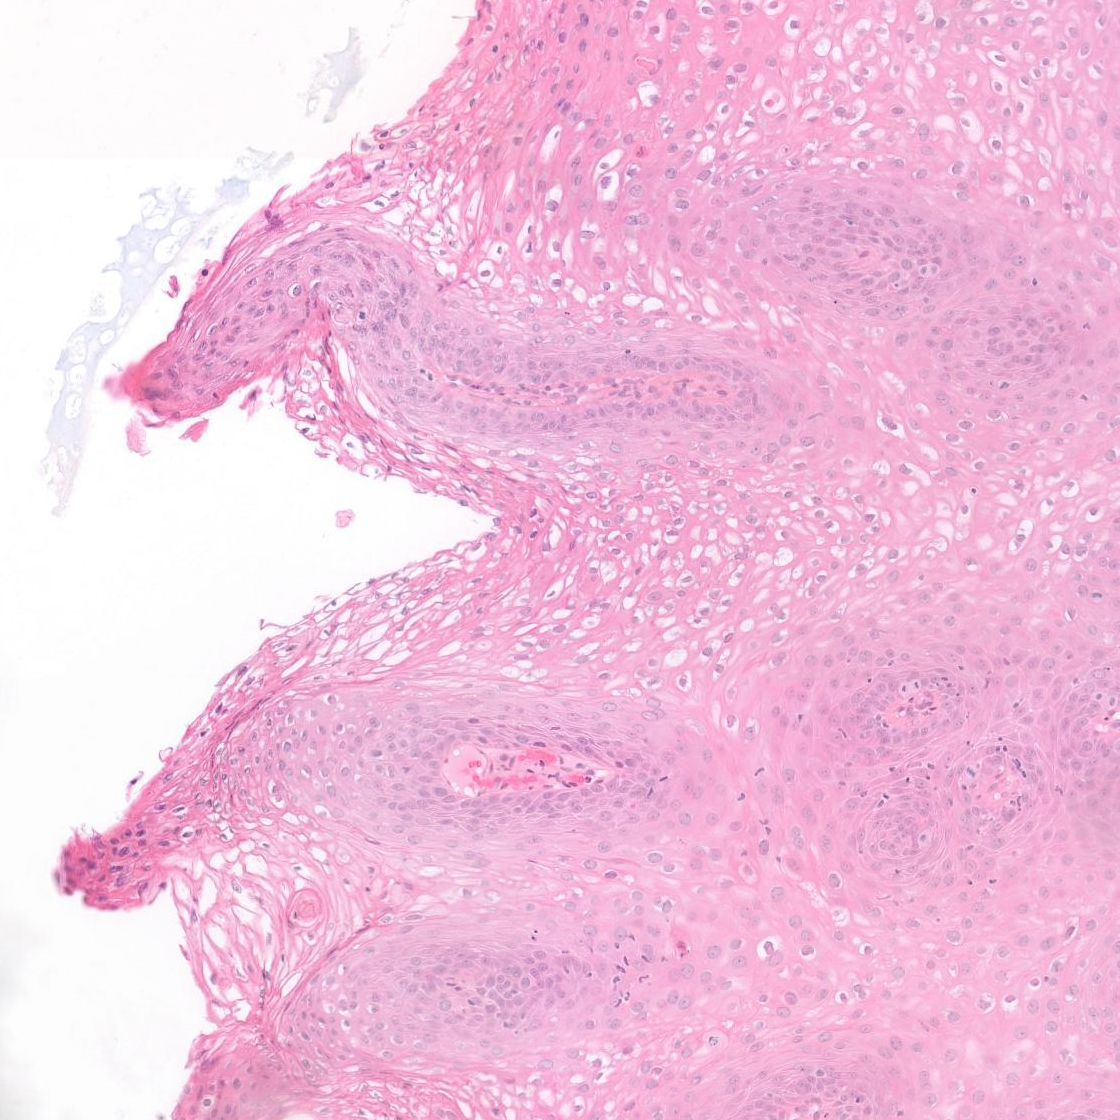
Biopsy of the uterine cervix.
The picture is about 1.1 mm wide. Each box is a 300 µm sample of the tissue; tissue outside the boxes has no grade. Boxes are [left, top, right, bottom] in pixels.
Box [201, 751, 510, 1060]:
LSIL (low-grade squamous intraepithelial lesion).
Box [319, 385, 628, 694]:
LSIL (low-grade squamous intraepithelial lesion).
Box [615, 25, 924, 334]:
LSIL (low-grade squamous intraepithelial lesion).